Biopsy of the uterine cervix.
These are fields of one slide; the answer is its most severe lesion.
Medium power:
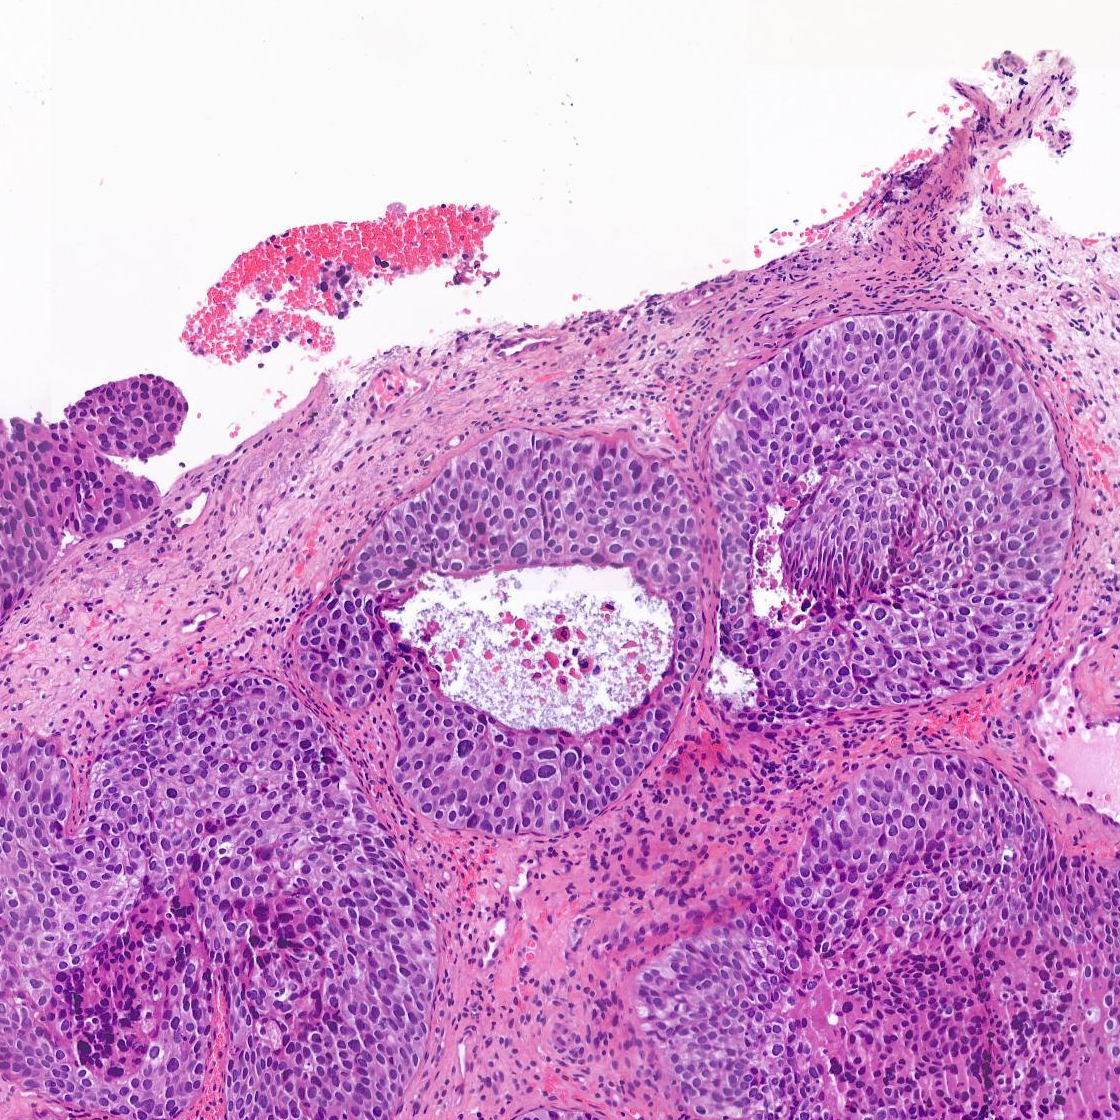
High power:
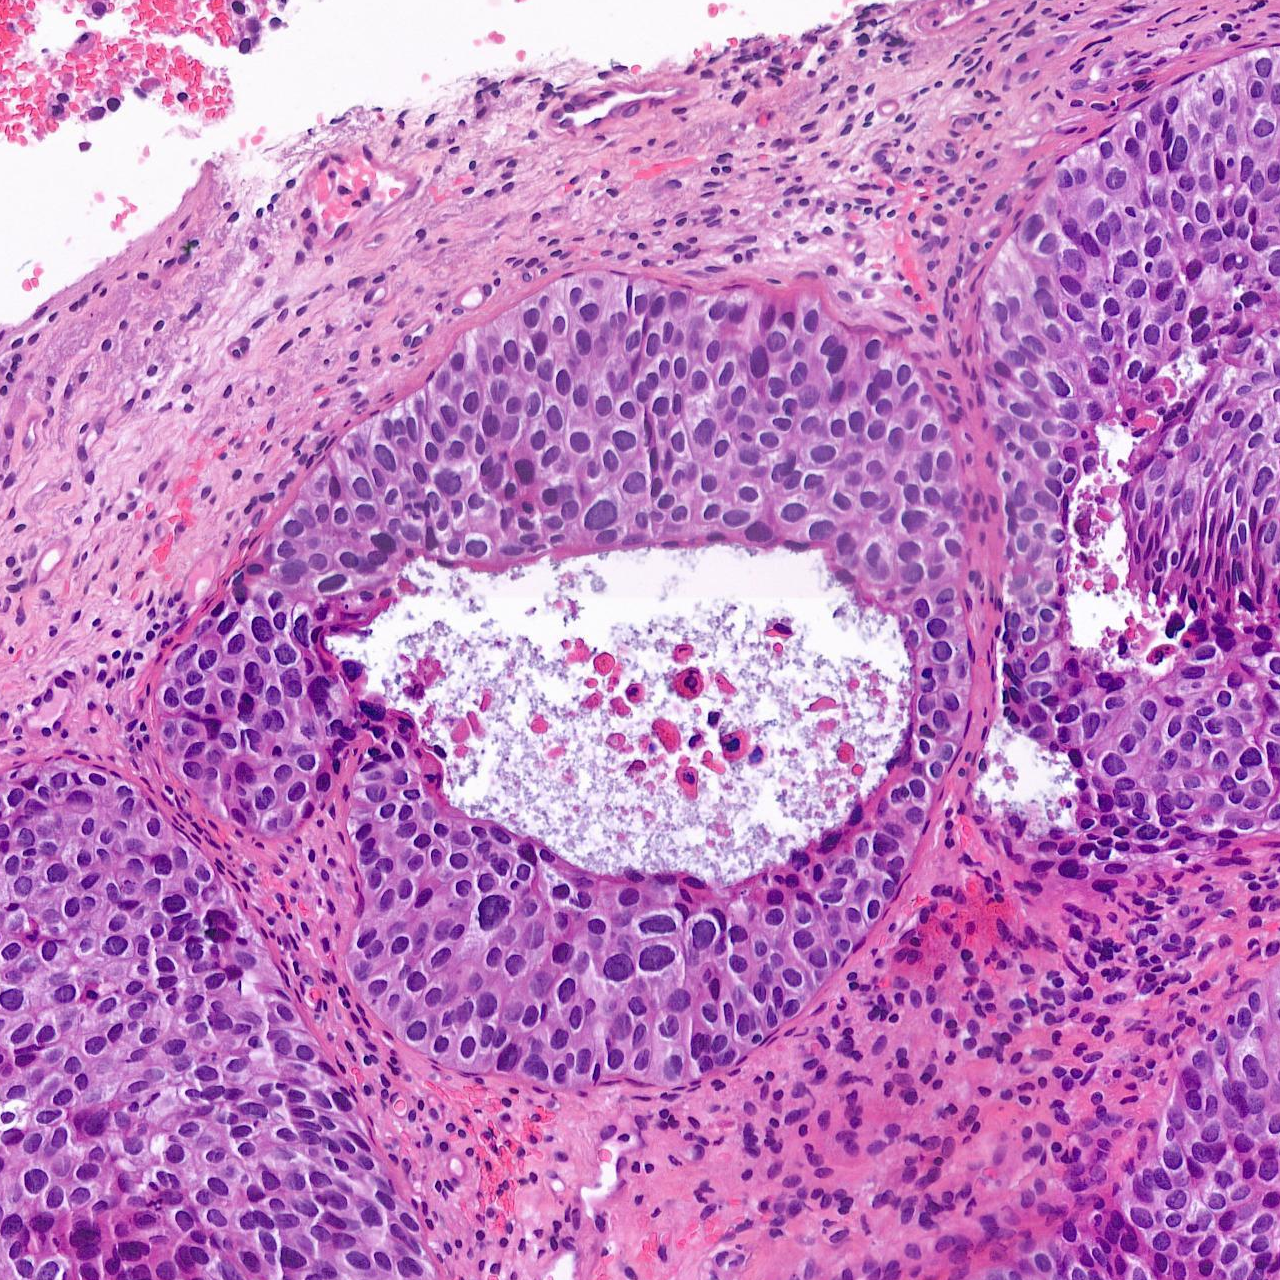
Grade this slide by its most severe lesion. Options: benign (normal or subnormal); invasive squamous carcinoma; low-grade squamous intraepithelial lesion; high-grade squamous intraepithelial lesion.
Invasive squamous carcinoma.